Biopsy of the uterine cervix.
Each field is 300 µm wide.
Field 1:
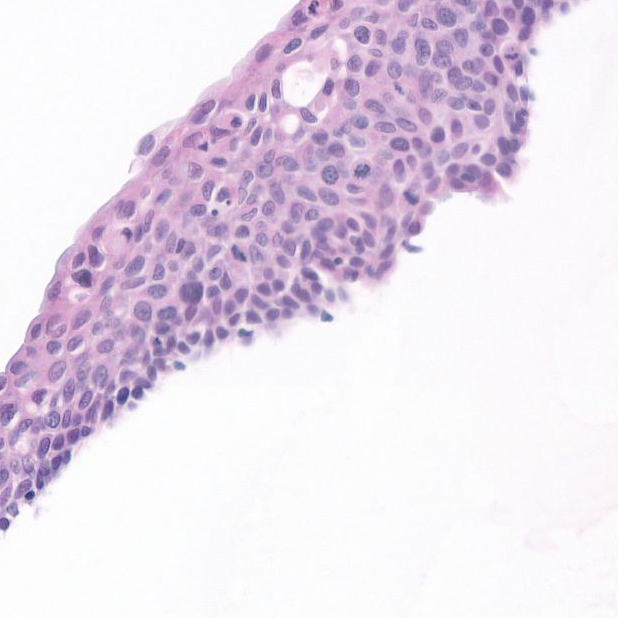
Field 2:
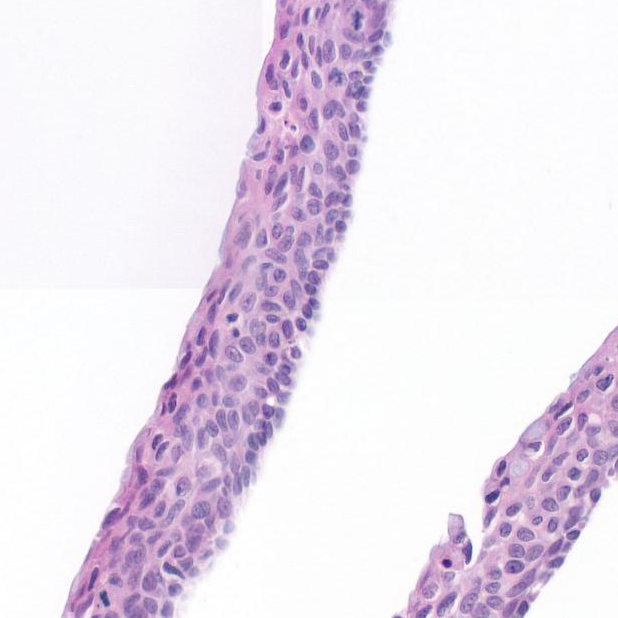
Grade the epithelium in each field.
Field 1: HSIL (high-grade squamous intraepithelial lesion).
Field 2: HSIL (high-grade squamous intraepithelial lesion).